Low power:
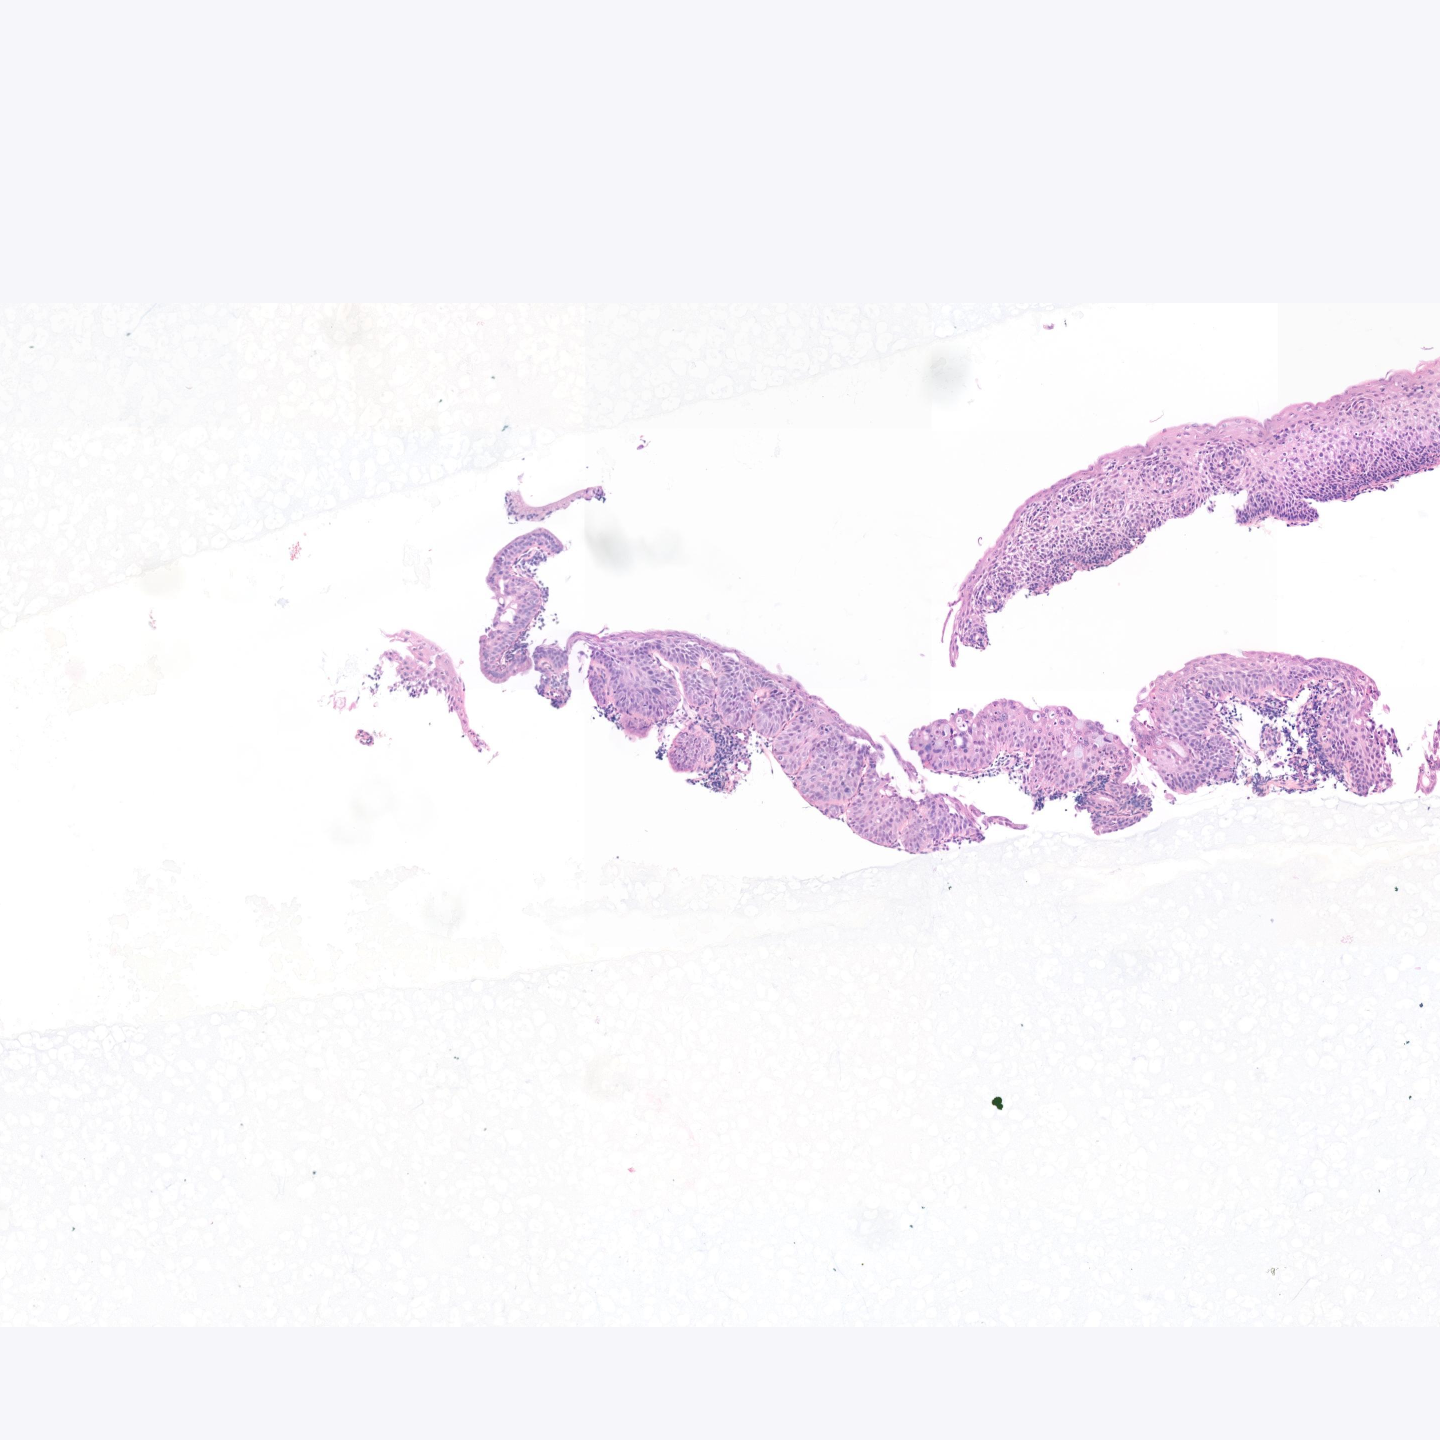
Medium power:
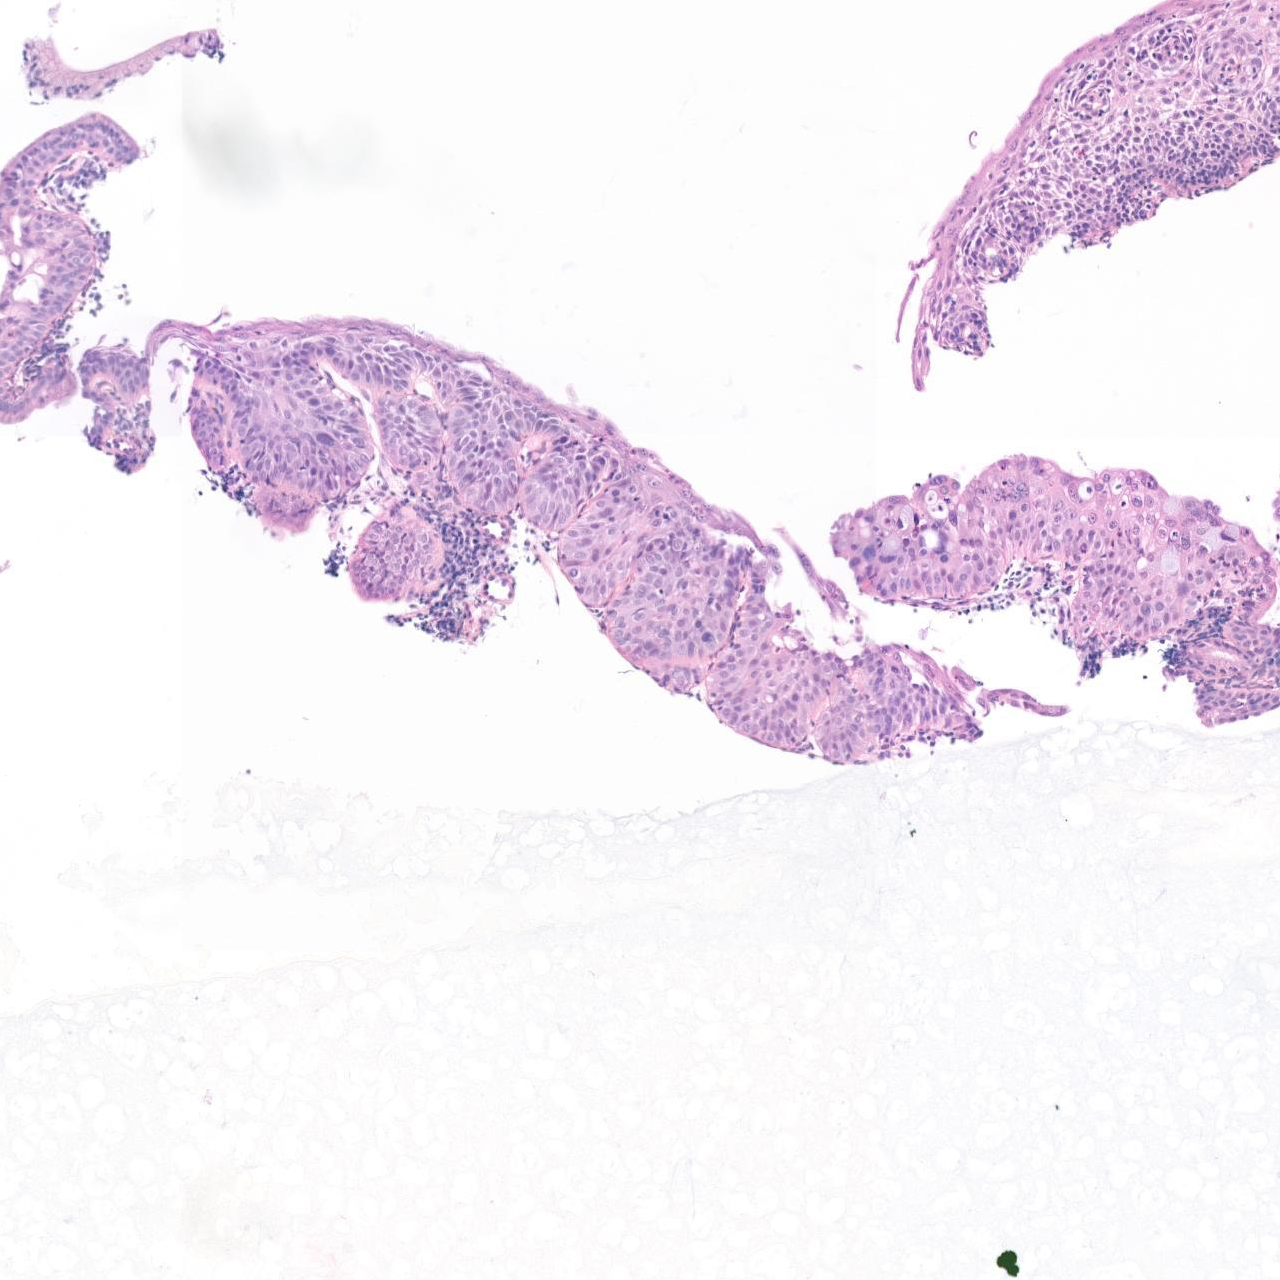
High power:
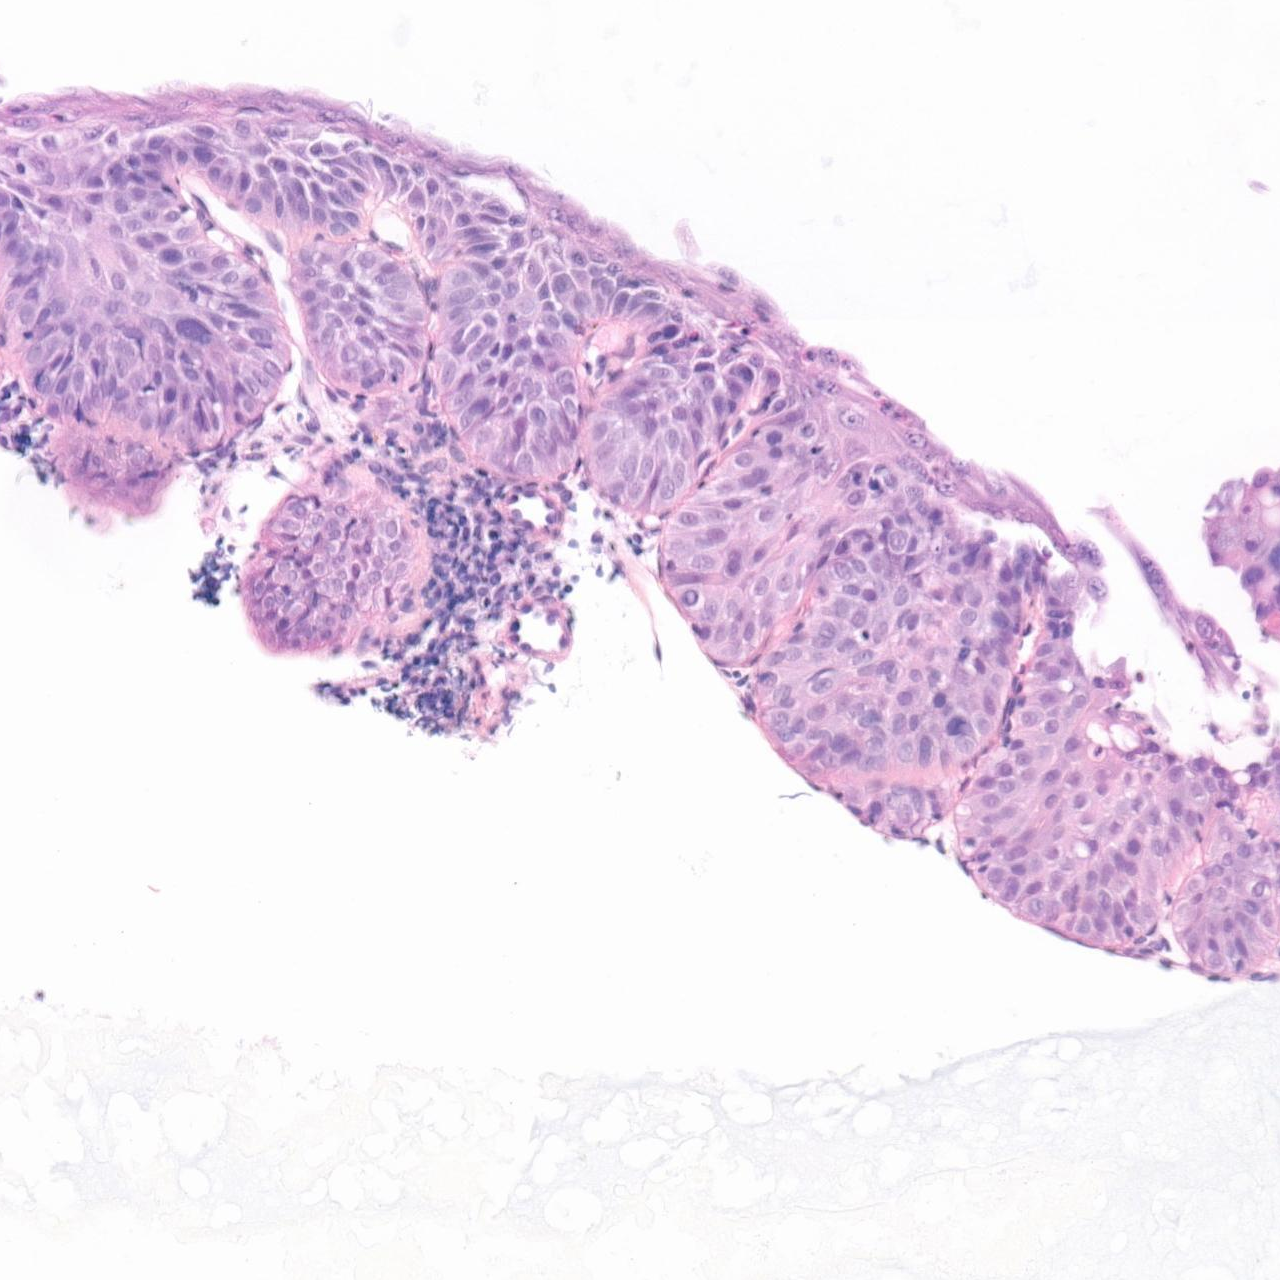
Cervical biopsy.
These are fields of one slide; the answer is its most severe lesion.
Most severe finding on the slide: high-grade squamous intraepithelial lesion.